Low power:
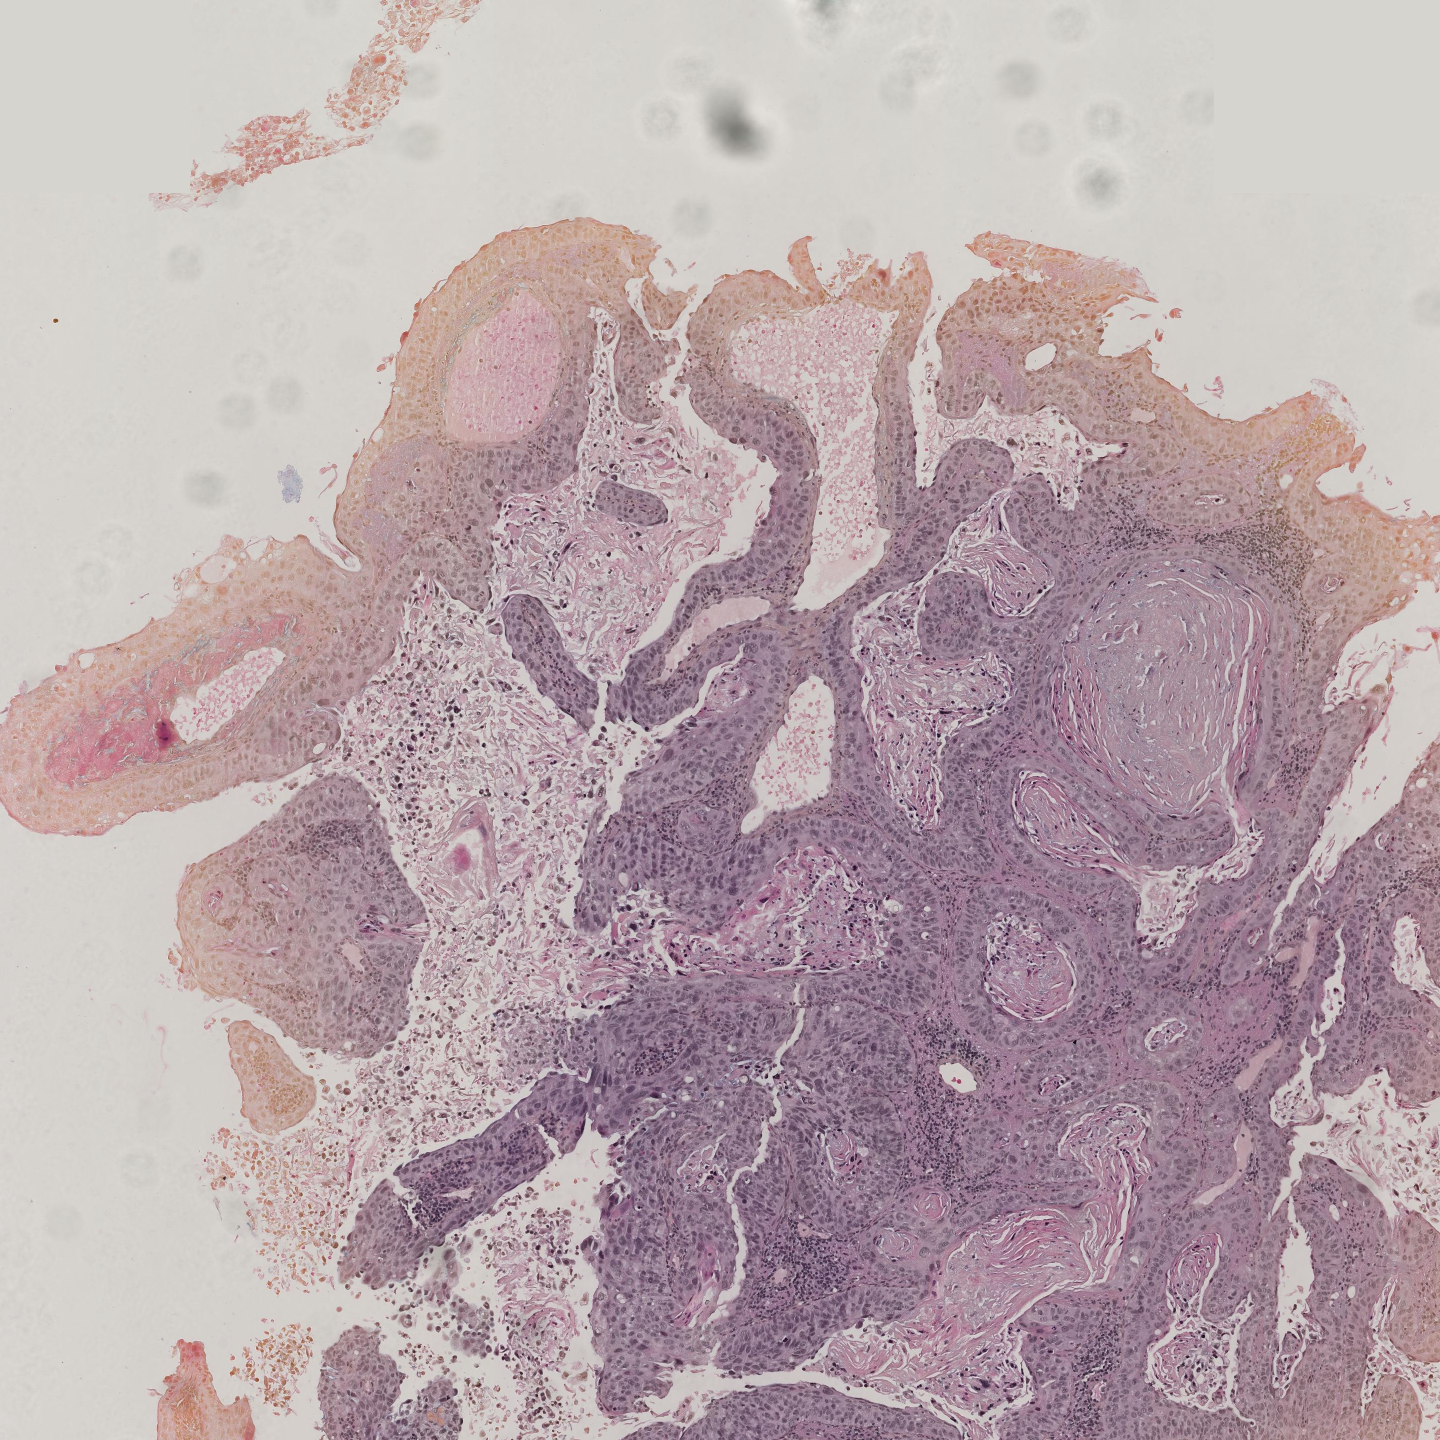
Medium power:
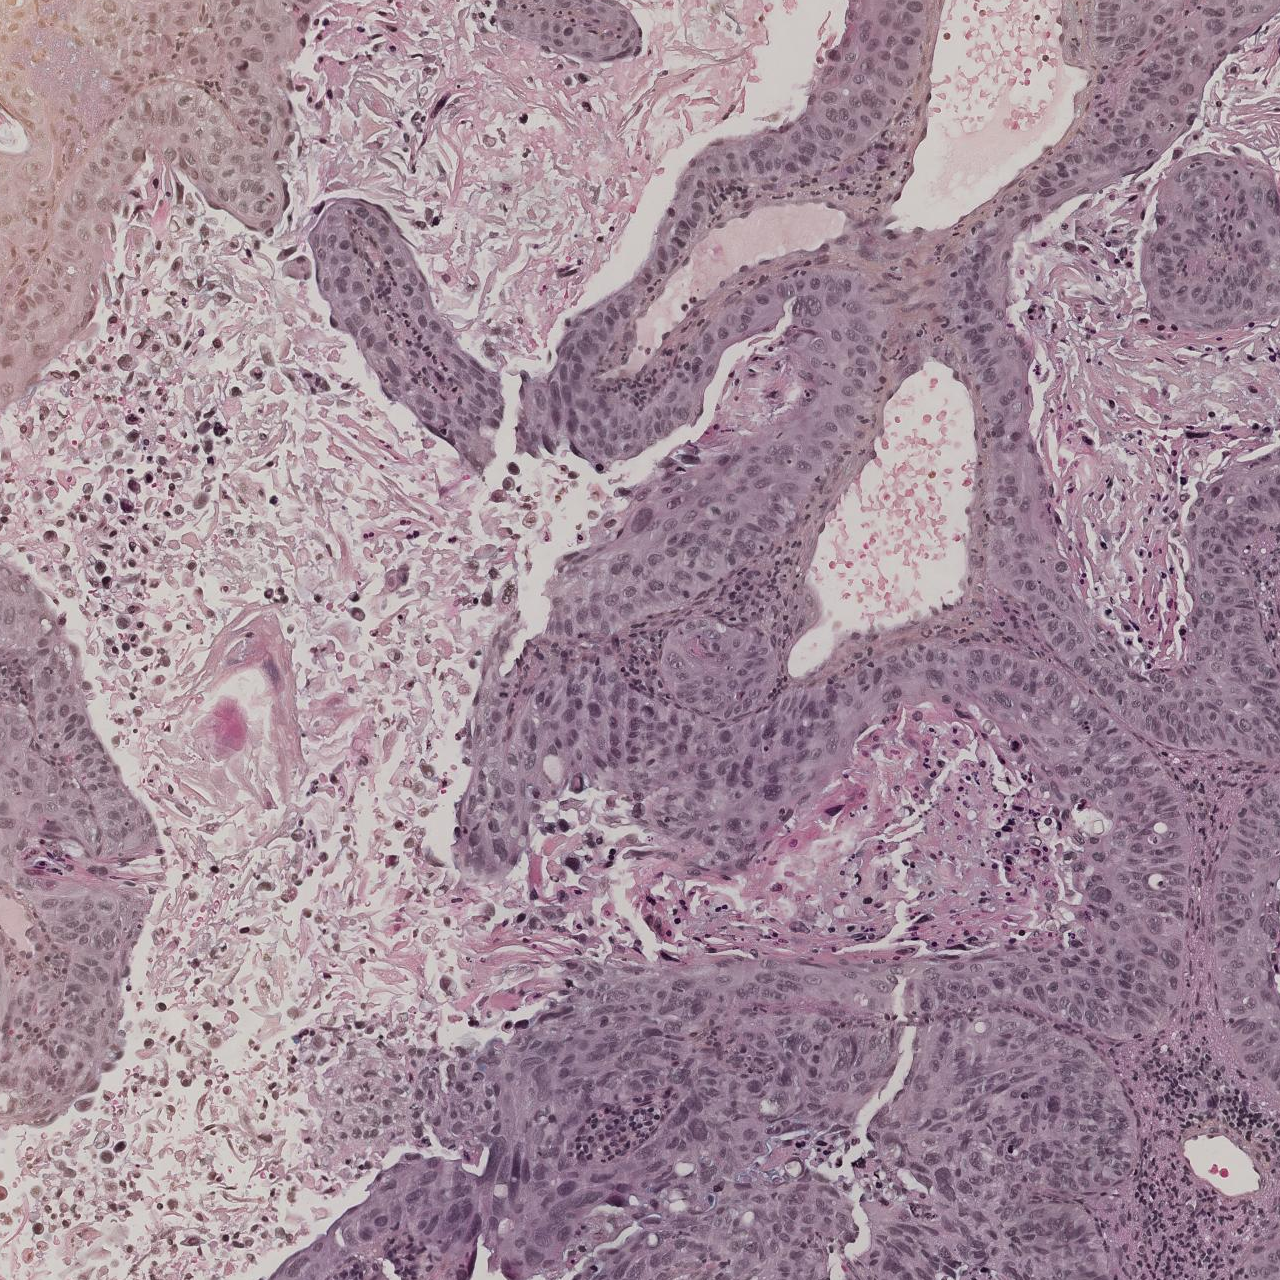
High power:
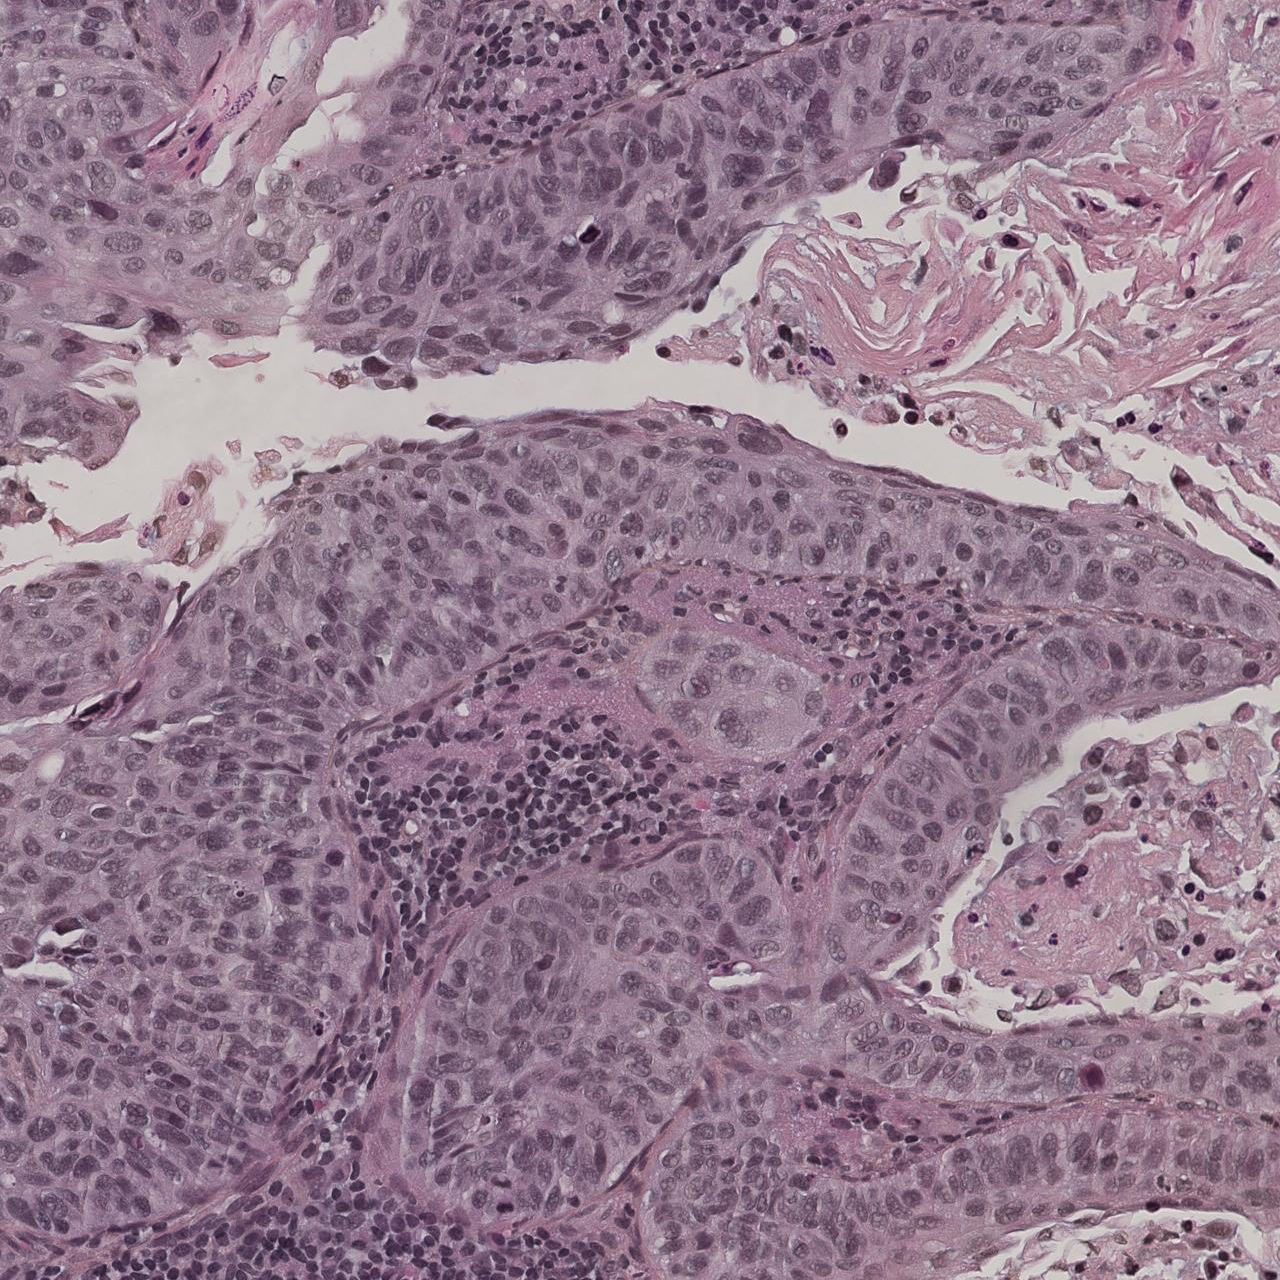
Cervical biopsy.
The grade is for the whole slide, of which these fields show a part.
Slide grade: invasive squamous carcinoma.